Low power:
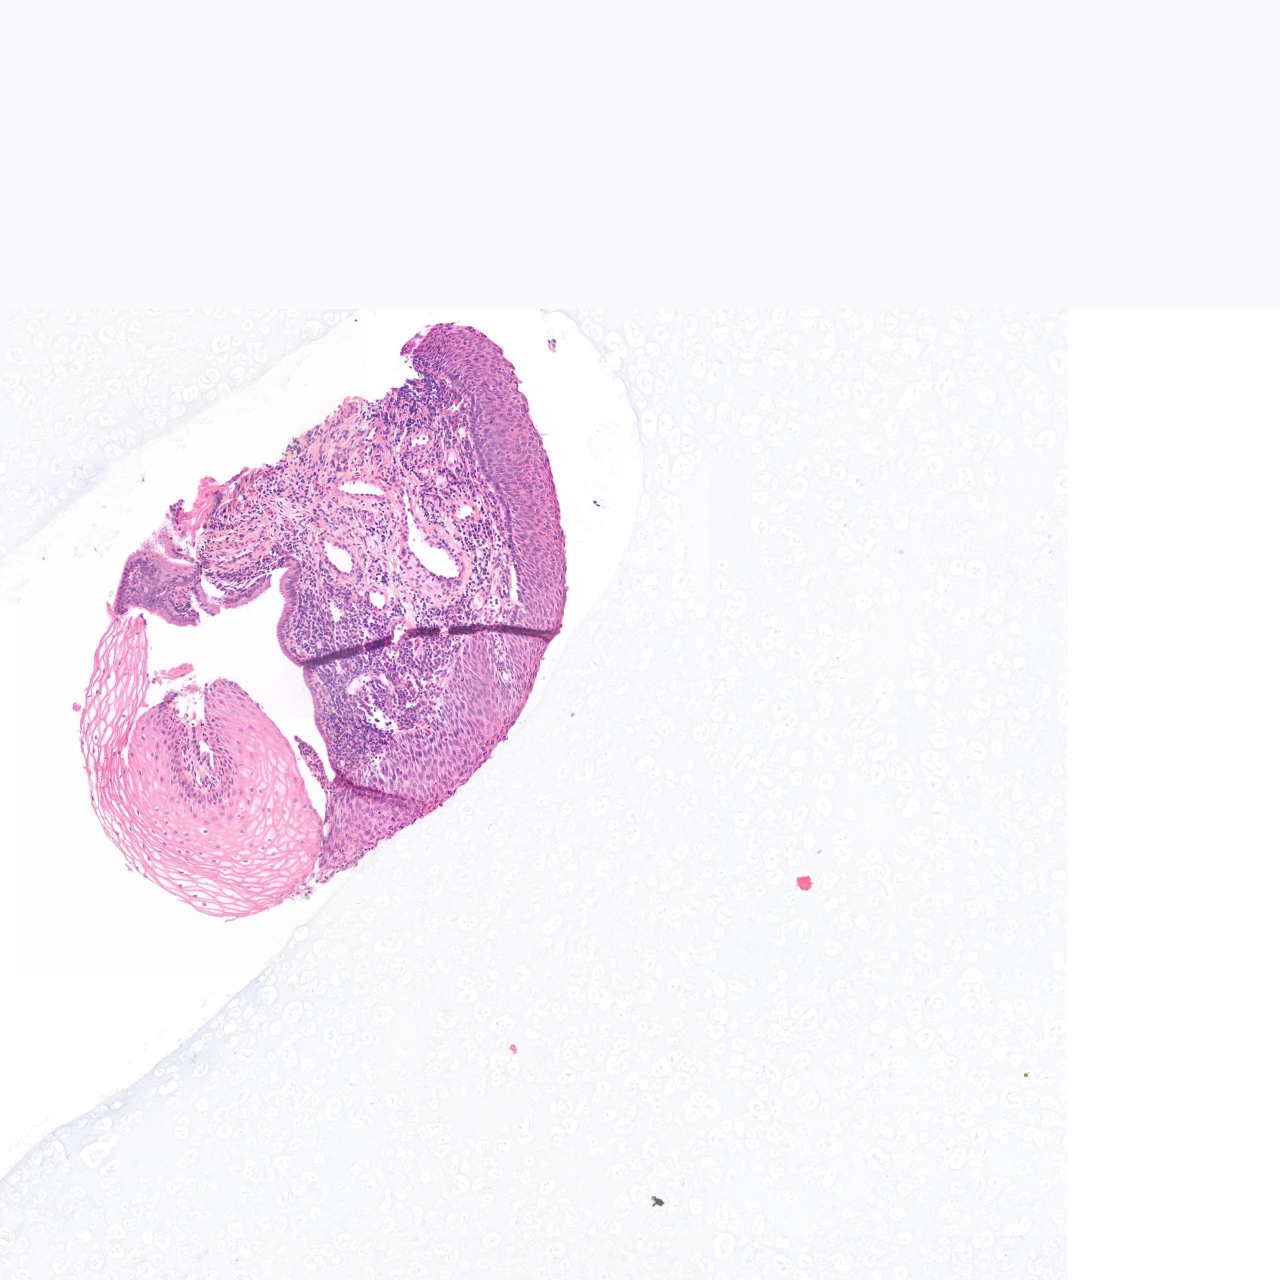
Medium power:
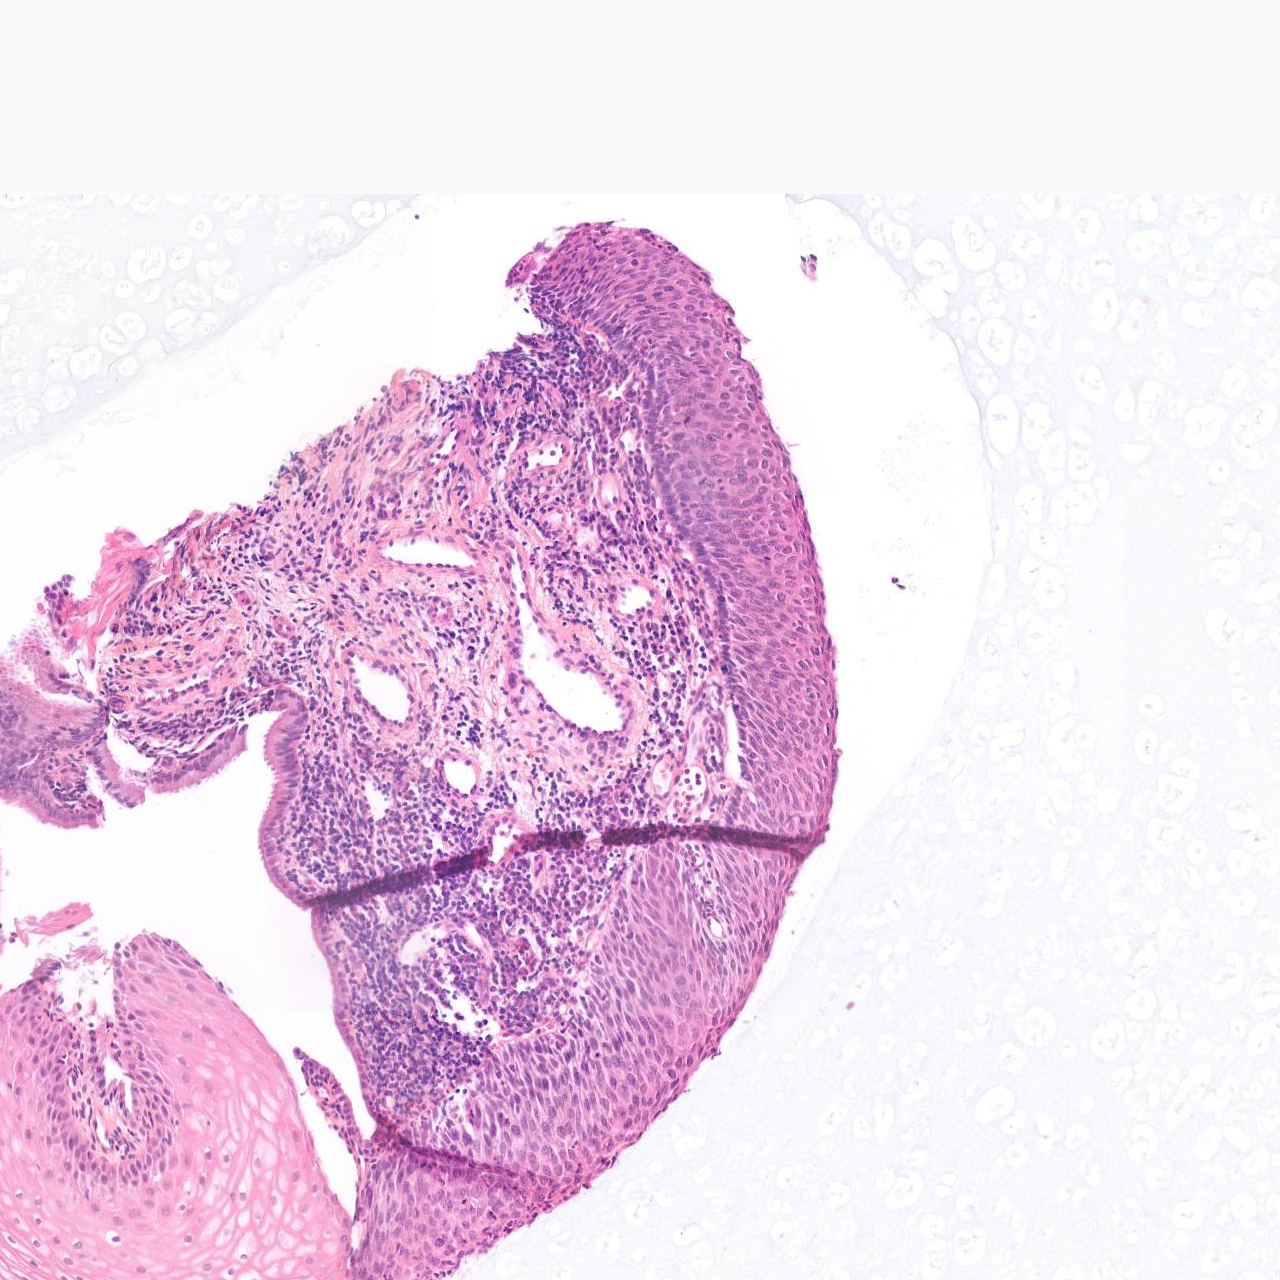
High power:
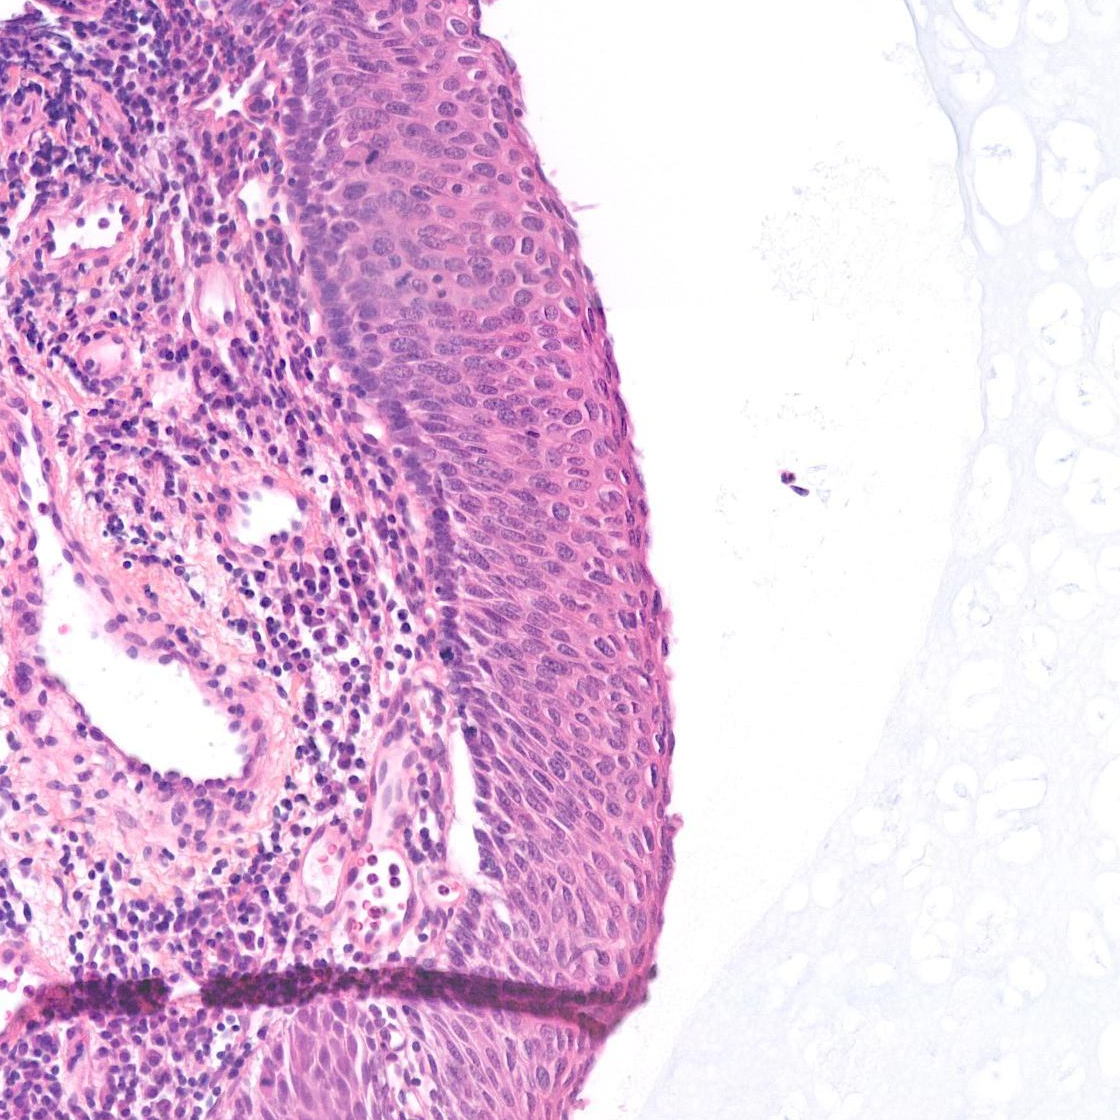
Biopsy of the uterine cervix.
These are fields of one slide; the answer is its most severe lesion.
Slide grade: HSIL (high-grade squamous intraepithelial lesion).